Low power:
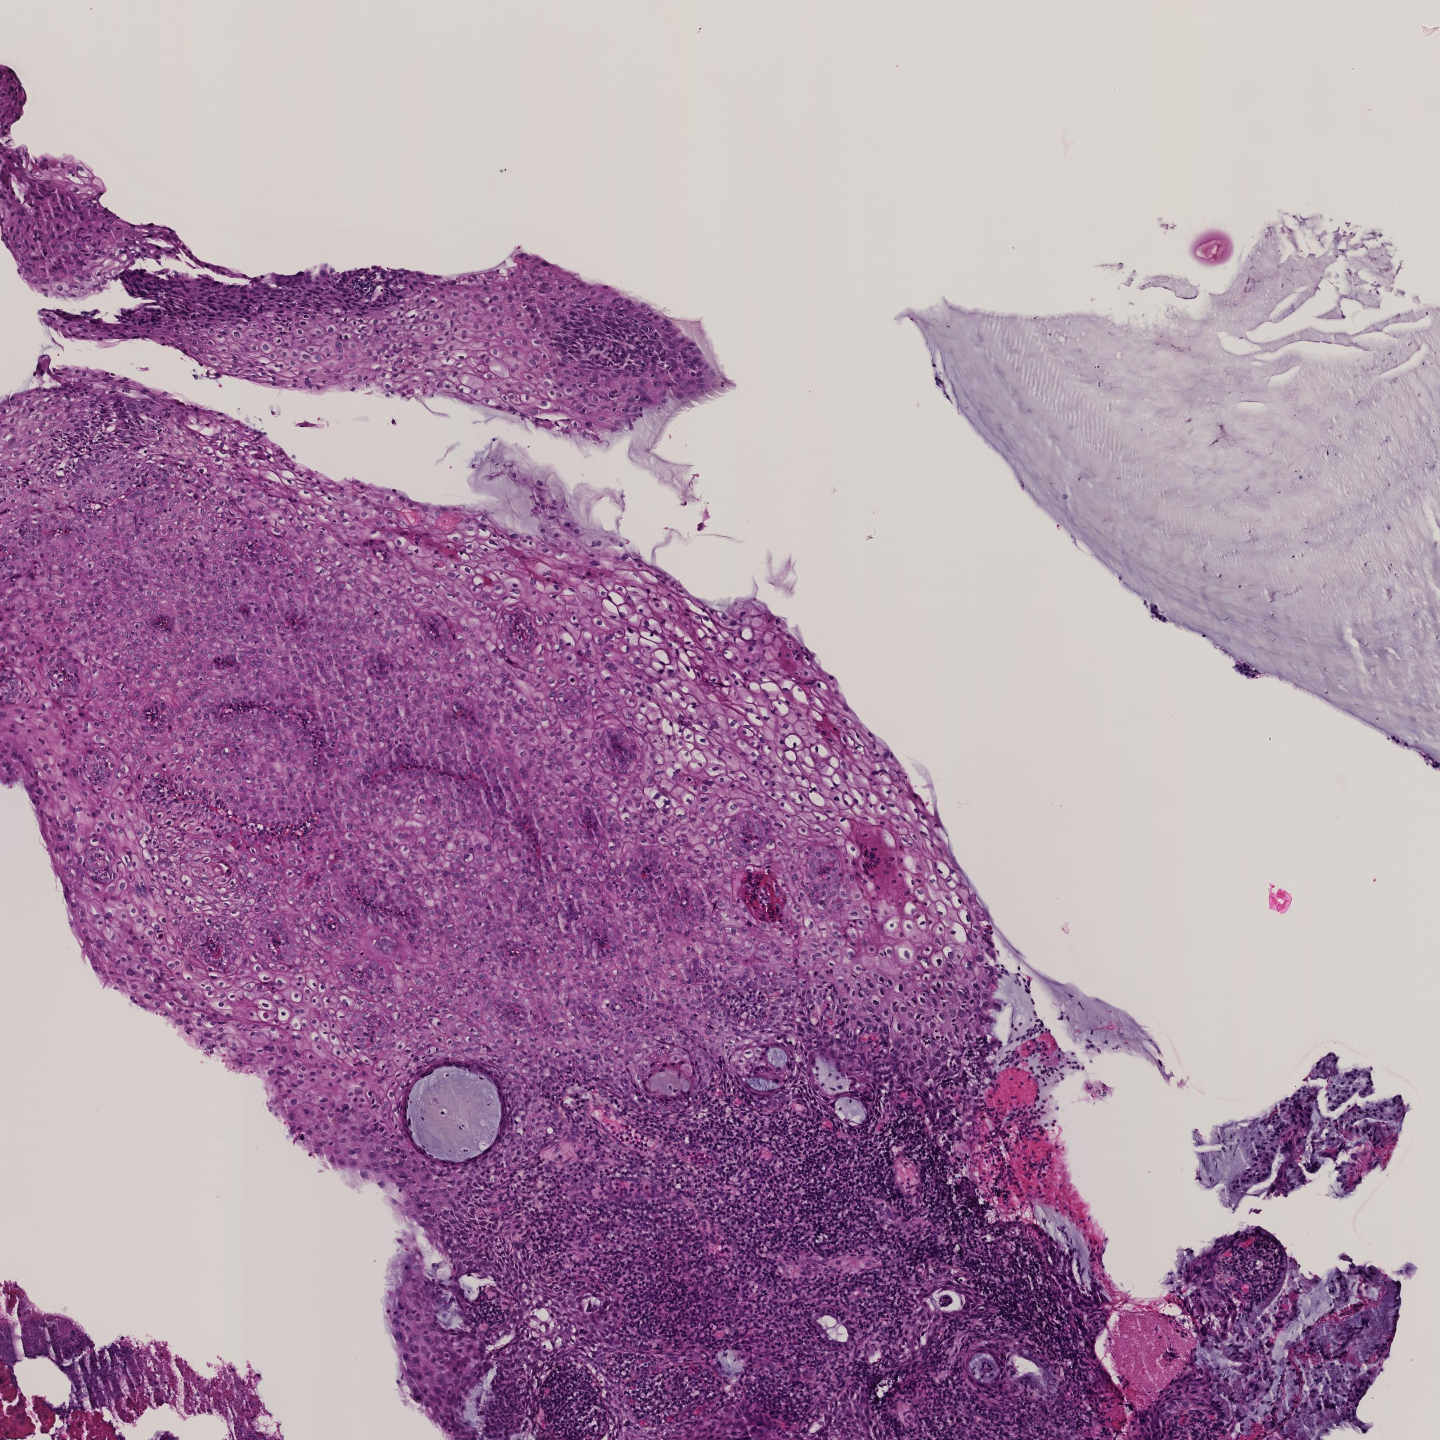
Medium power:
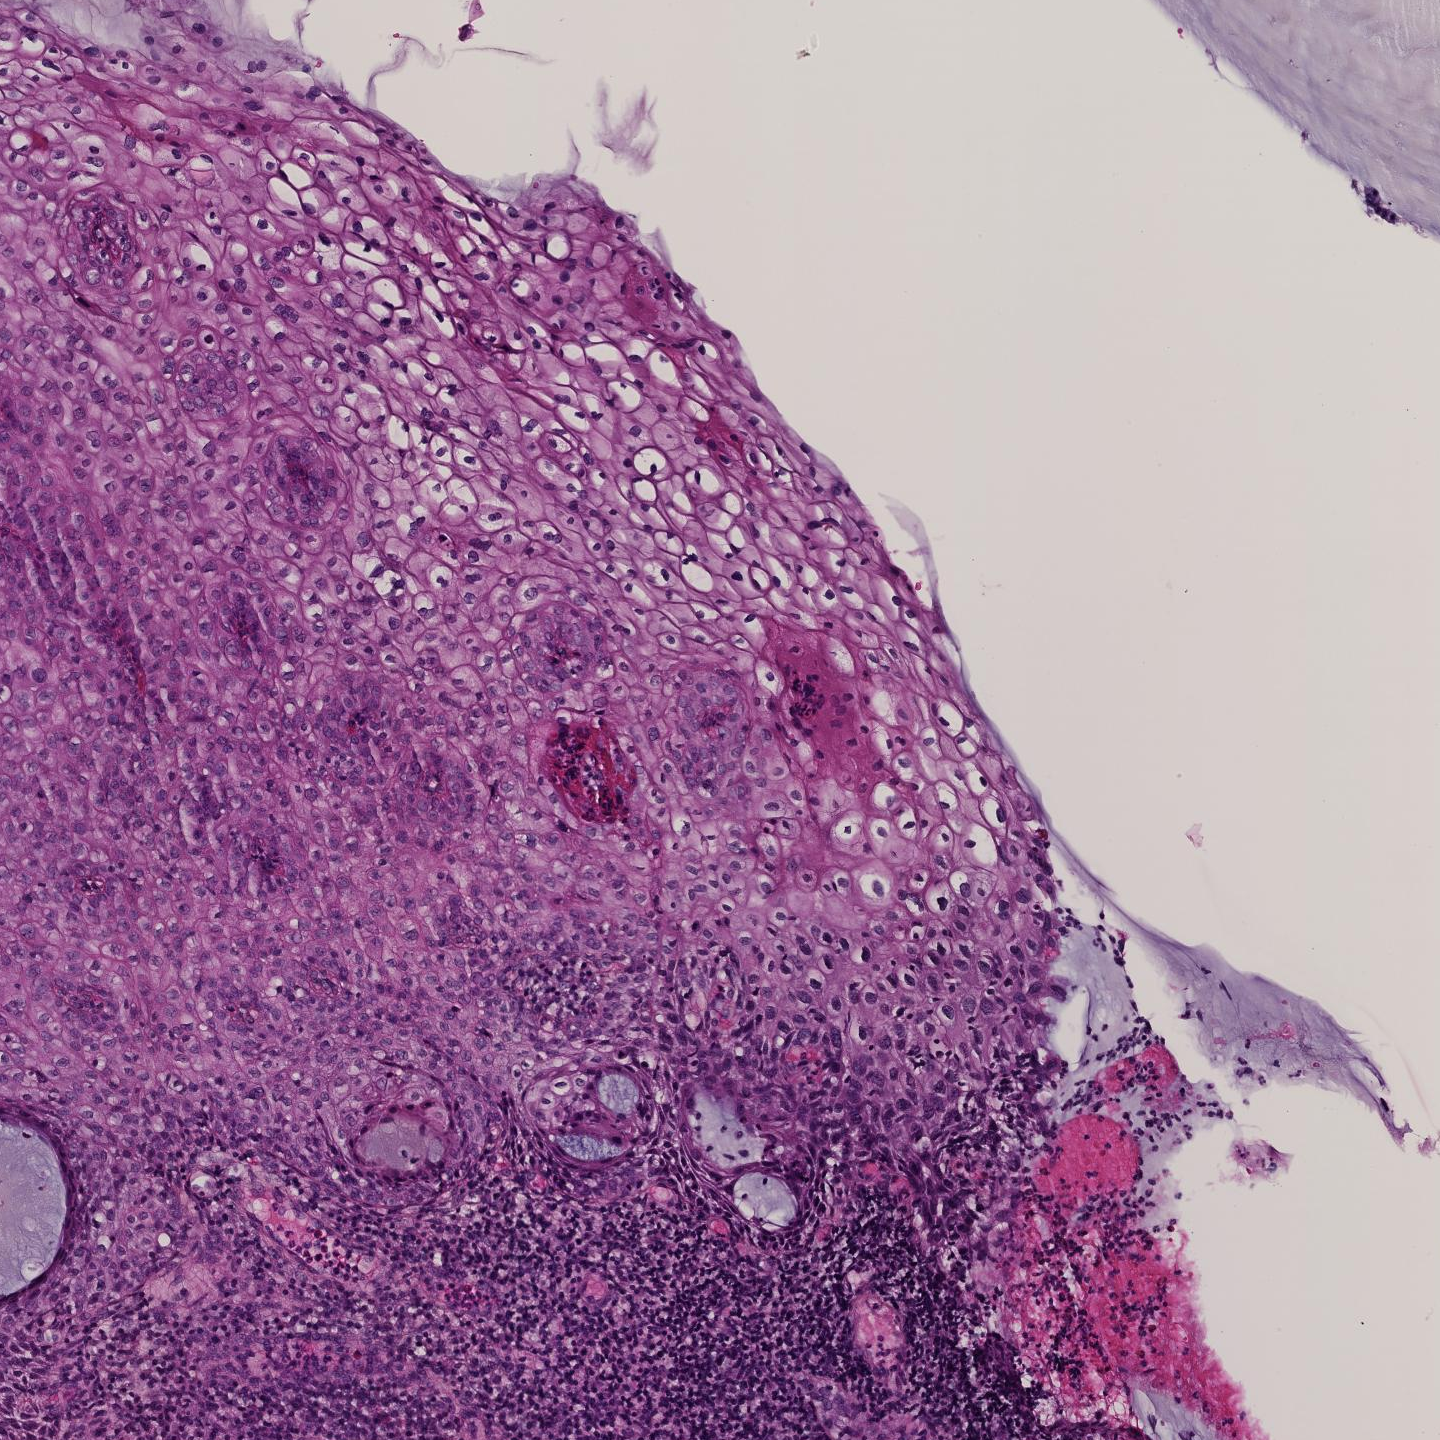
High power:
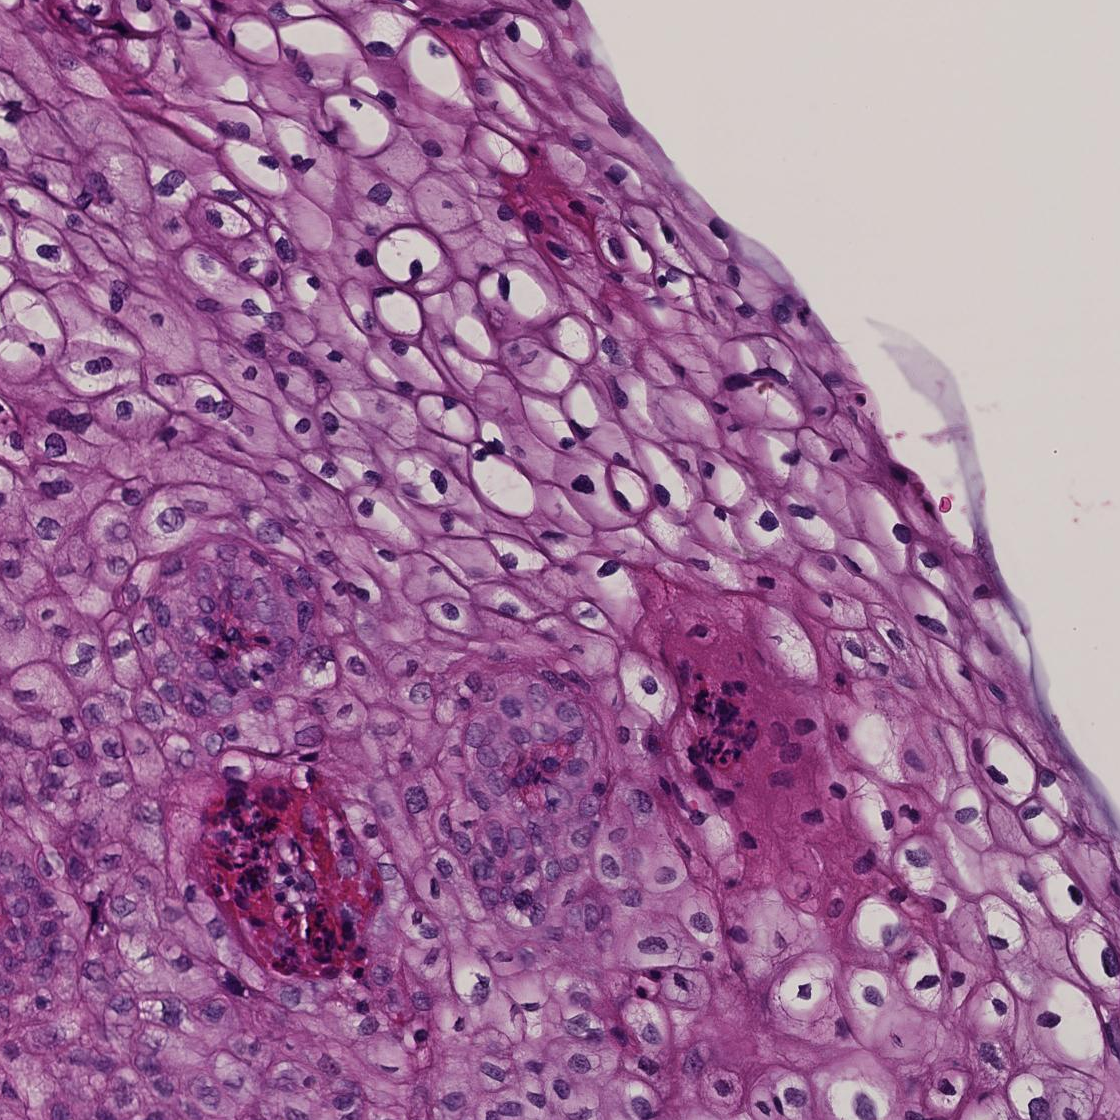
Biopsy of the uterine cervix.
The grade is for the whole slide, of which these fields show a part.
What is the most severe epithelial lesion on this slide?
Slide grade: LSIL (low-grade squamous intraepithelial lesion).